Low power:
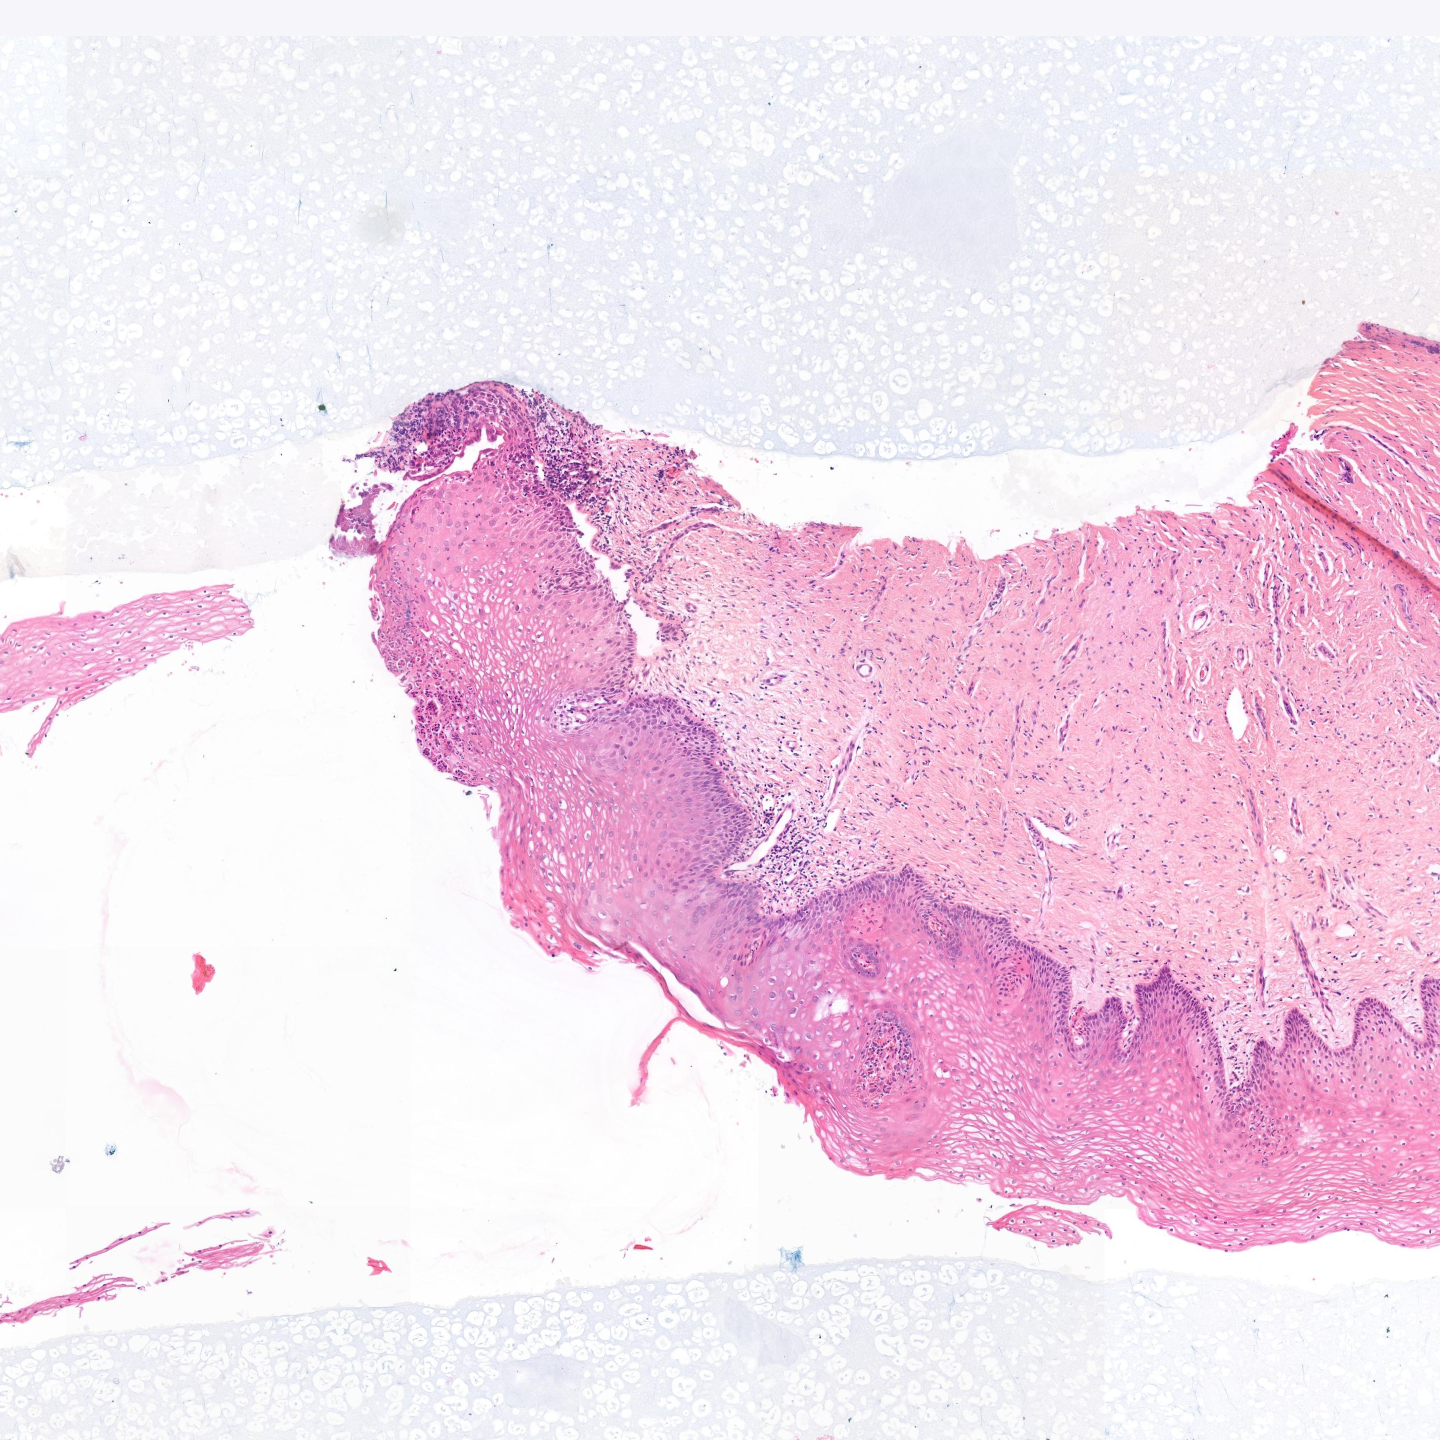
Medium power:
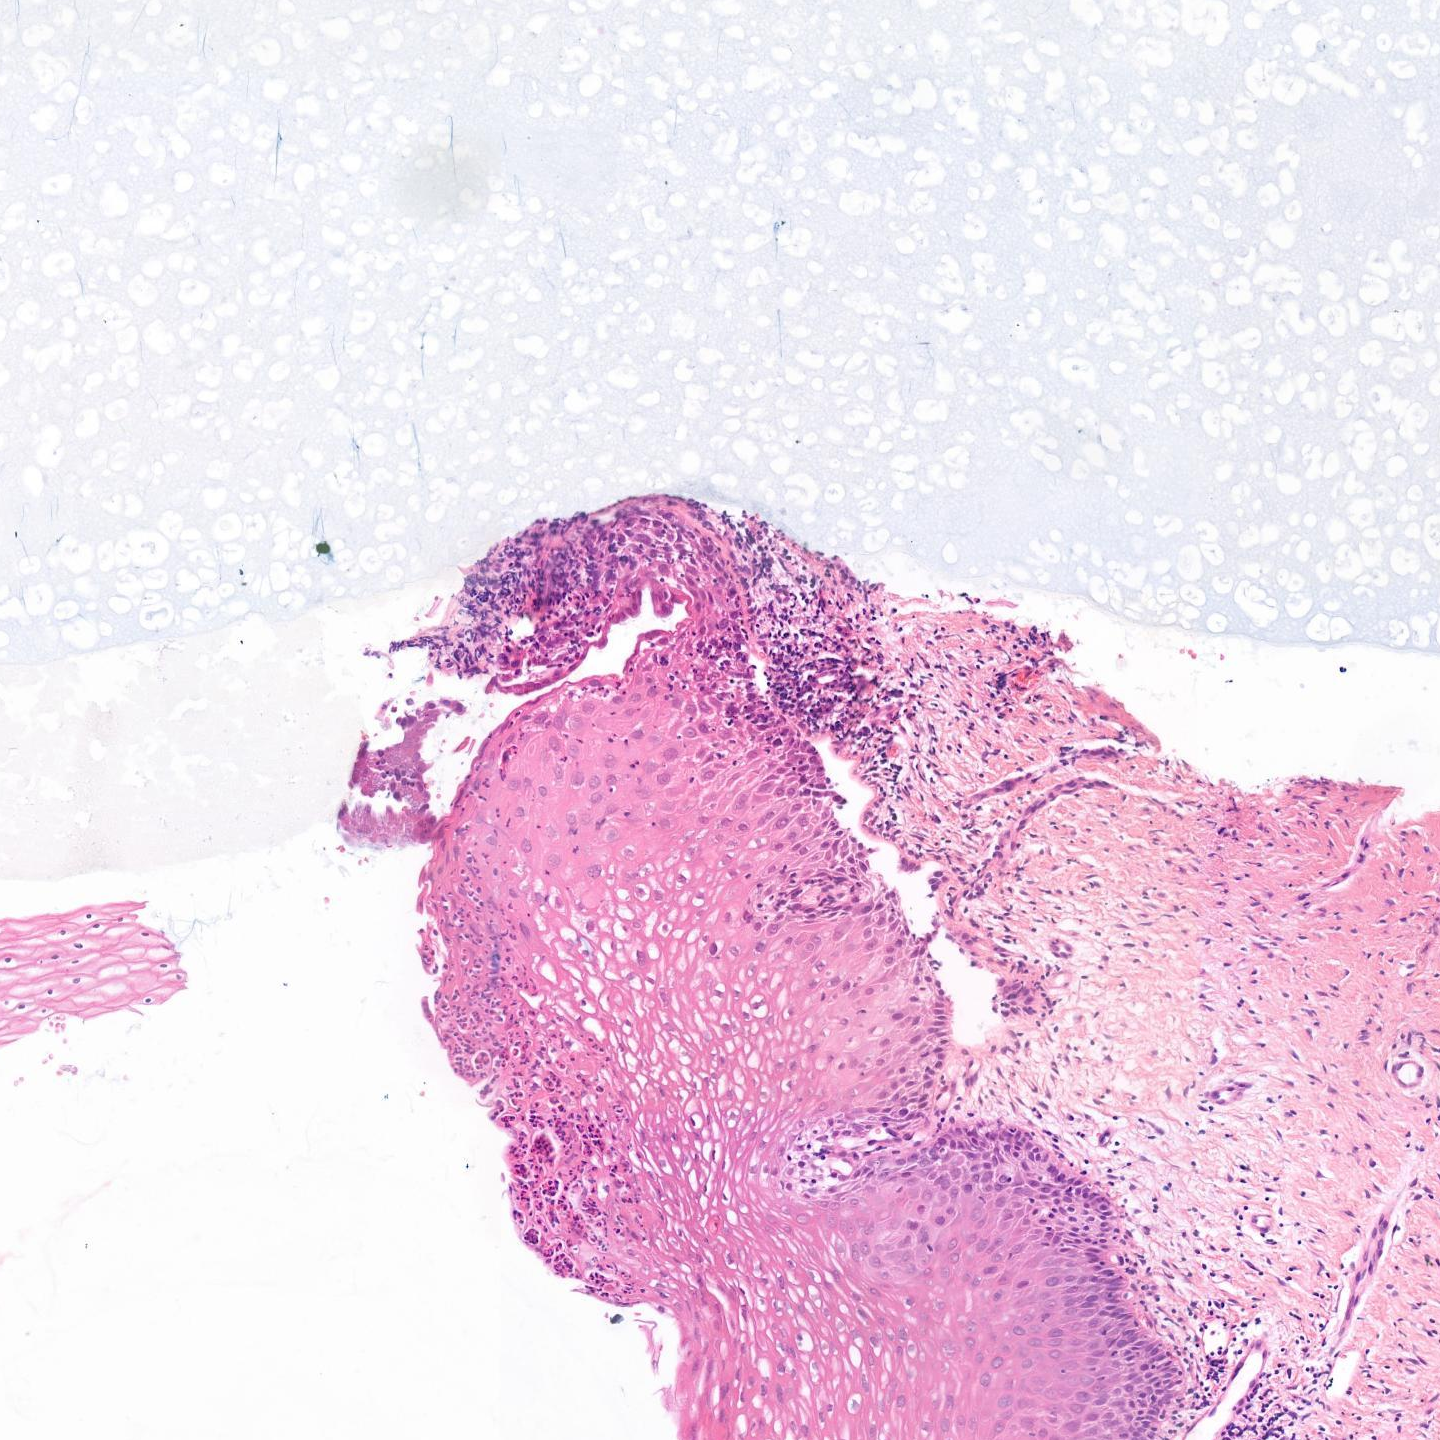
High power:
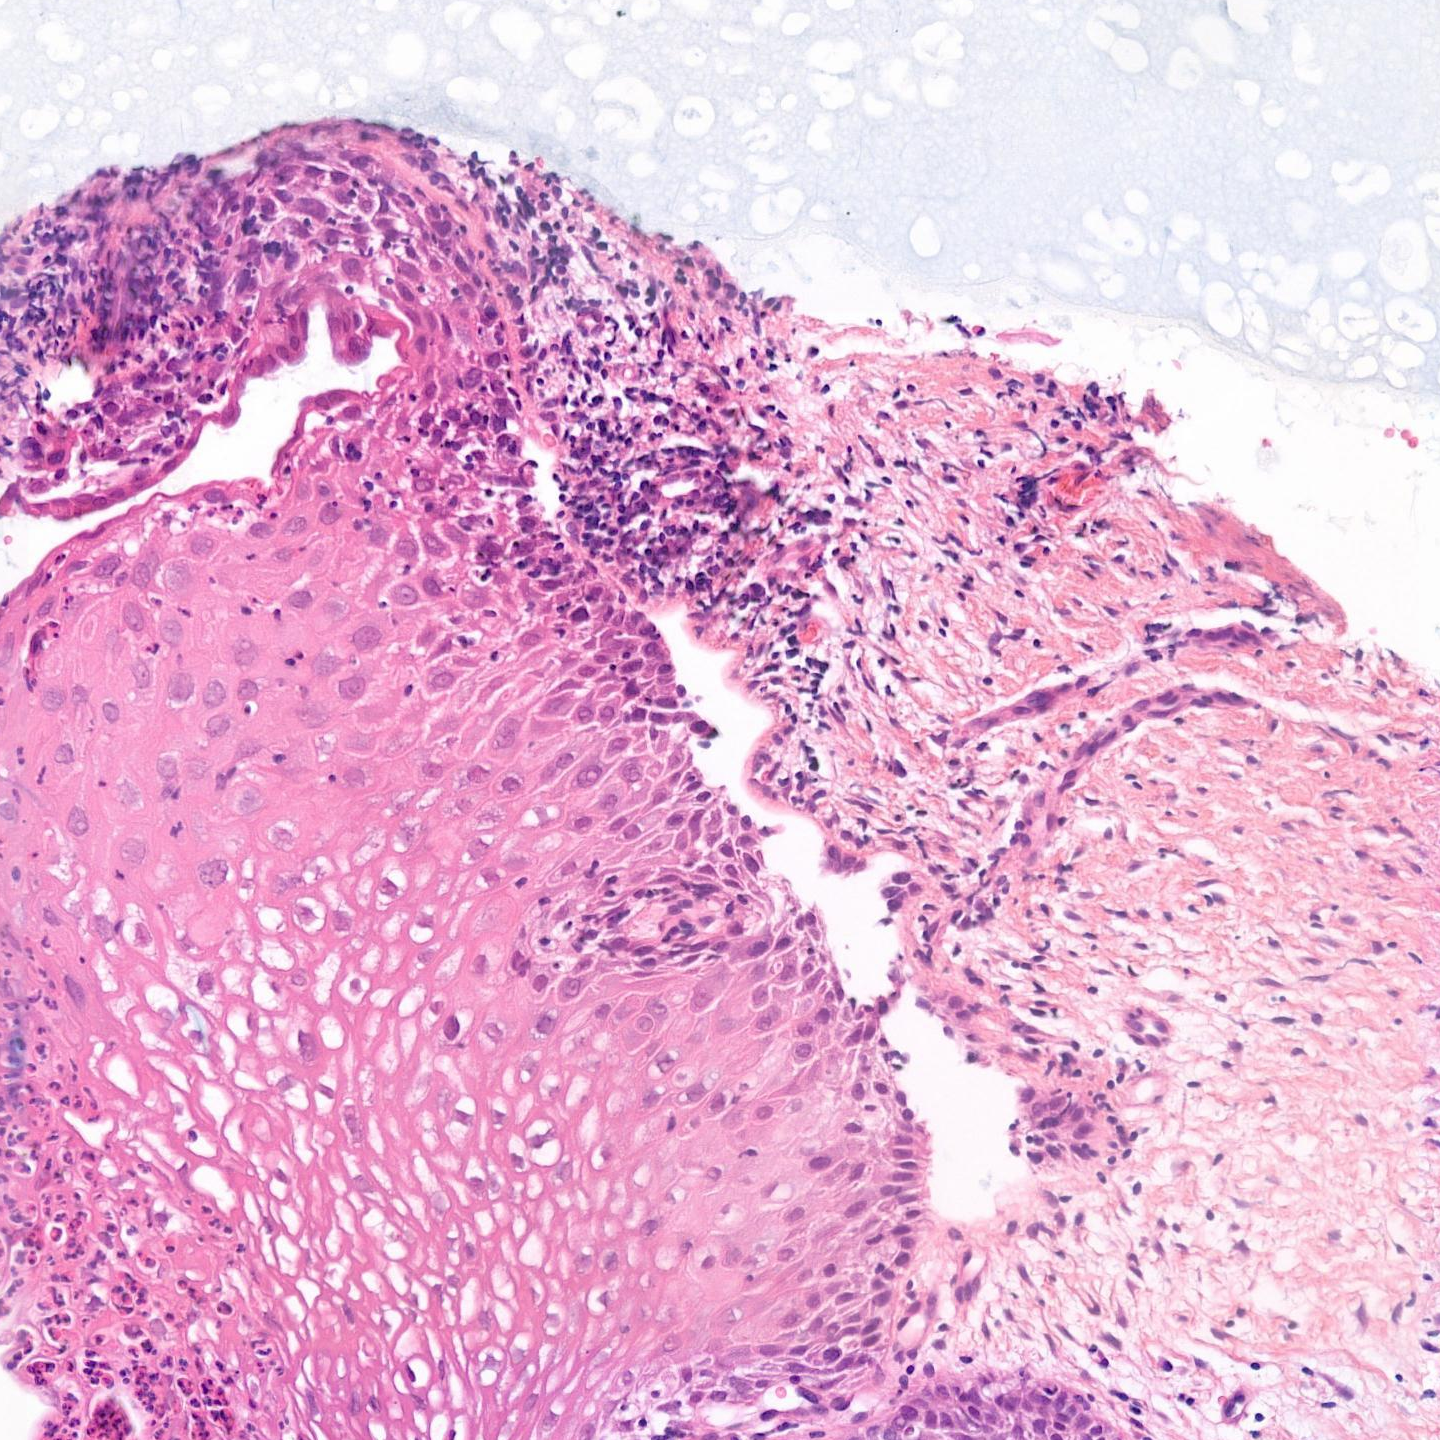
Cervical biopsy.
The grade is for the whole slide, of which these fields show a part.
LSIL (low-grade squamous intraepithelial lesion).